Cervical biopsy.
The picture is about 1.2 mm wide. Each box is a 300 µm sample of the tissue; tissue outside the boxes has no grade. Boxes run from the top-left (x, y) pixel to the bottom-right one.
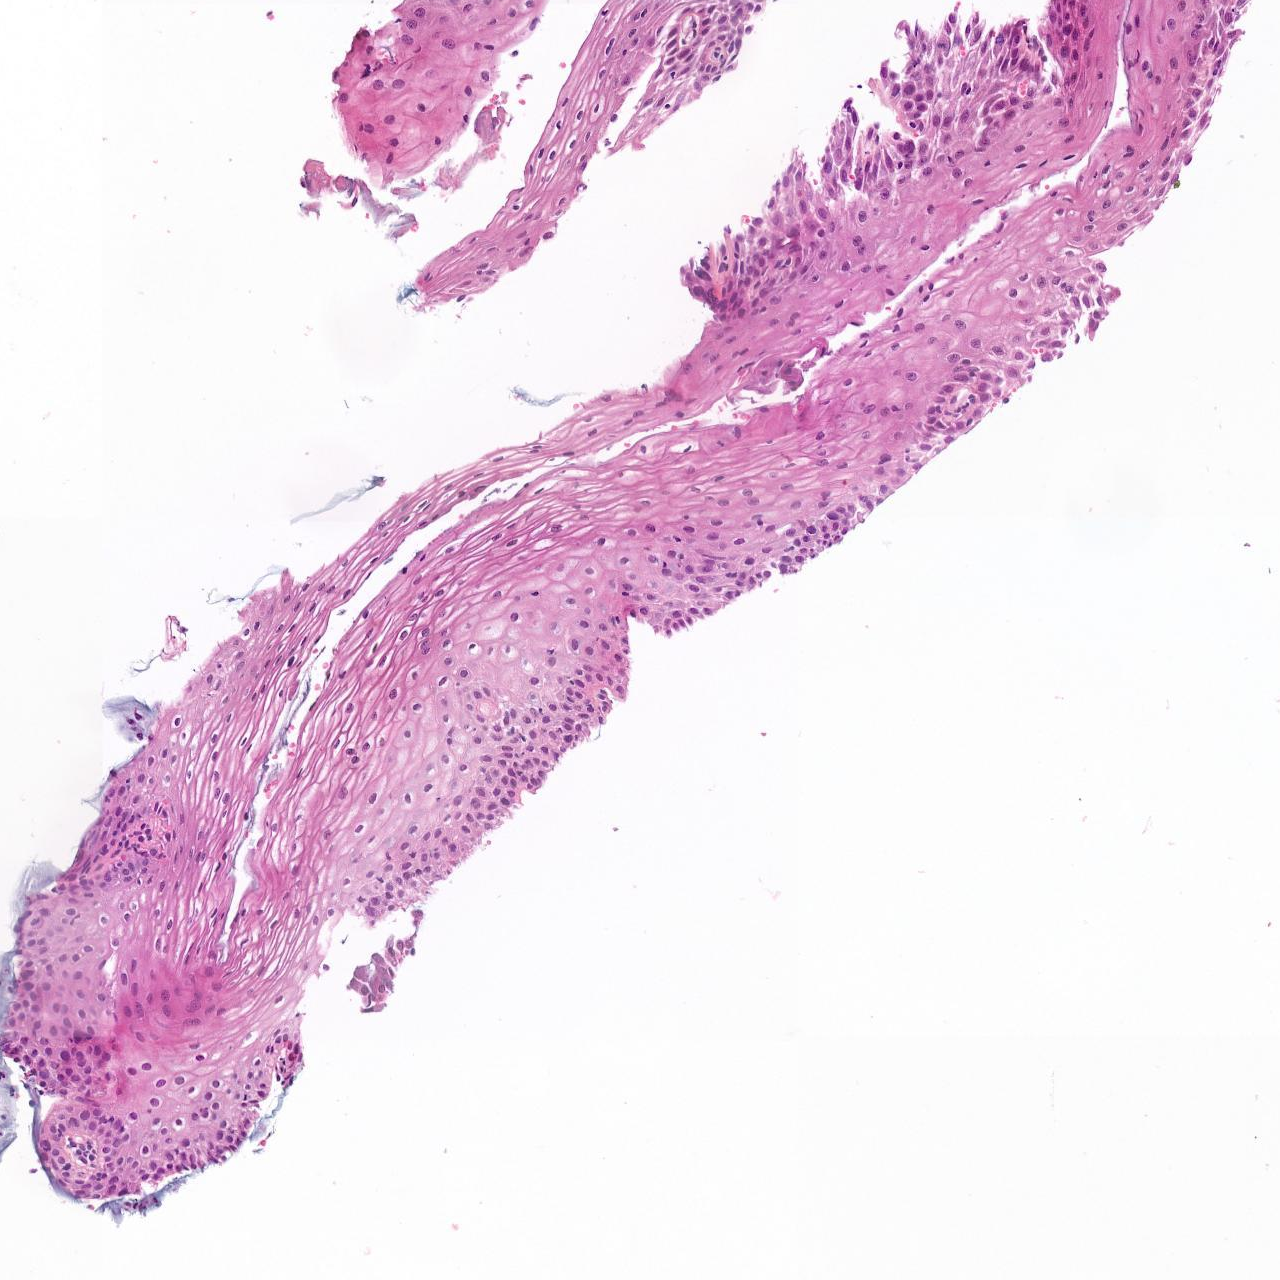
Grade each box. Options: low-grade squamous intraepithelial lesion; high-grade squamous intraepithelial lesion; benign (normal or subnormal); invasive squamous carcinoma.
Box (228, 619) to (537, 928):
Benign (normal or subnormal).
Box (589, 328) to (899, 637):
Benign (normal or subnormal).